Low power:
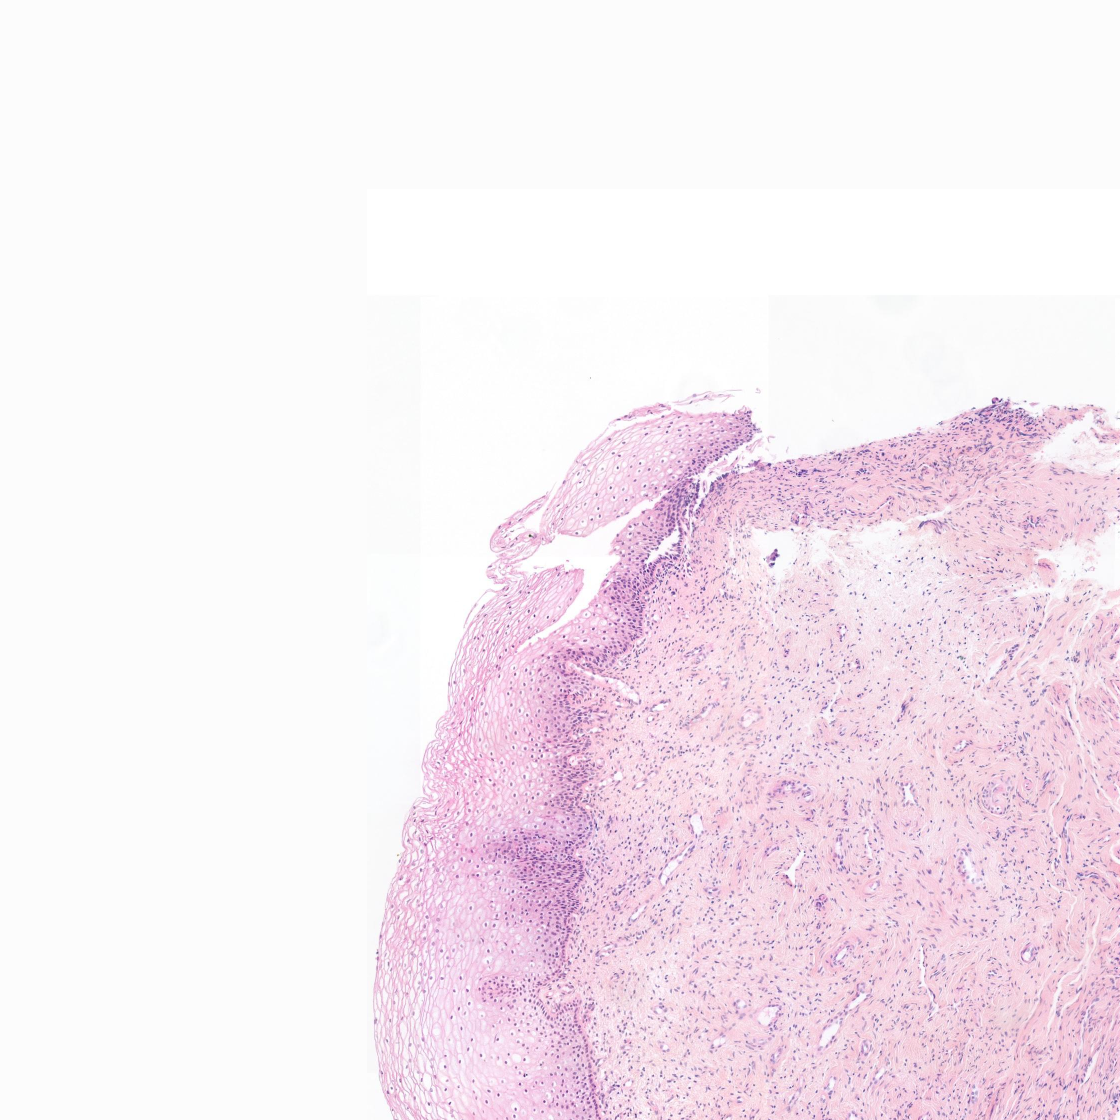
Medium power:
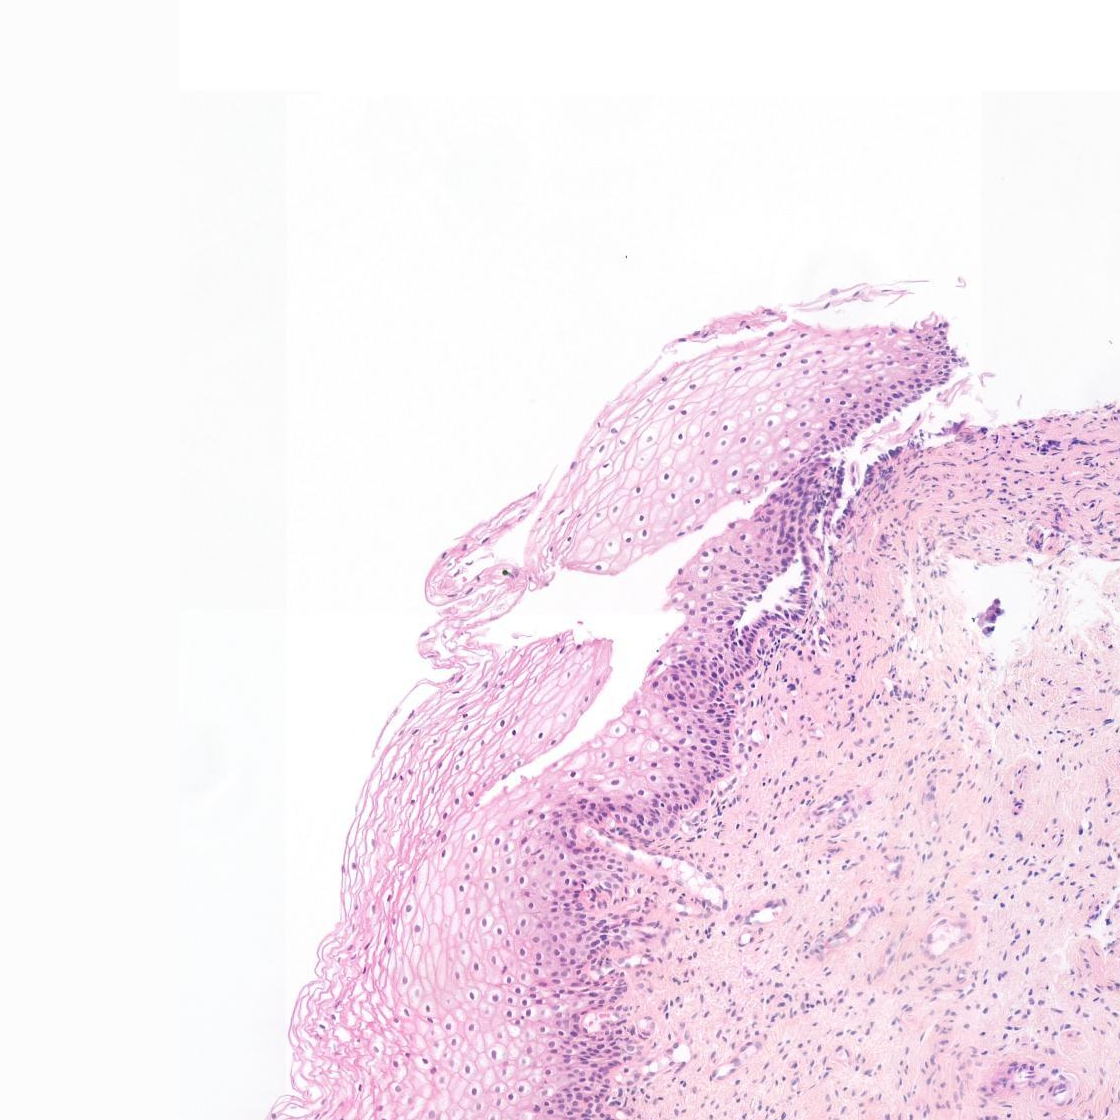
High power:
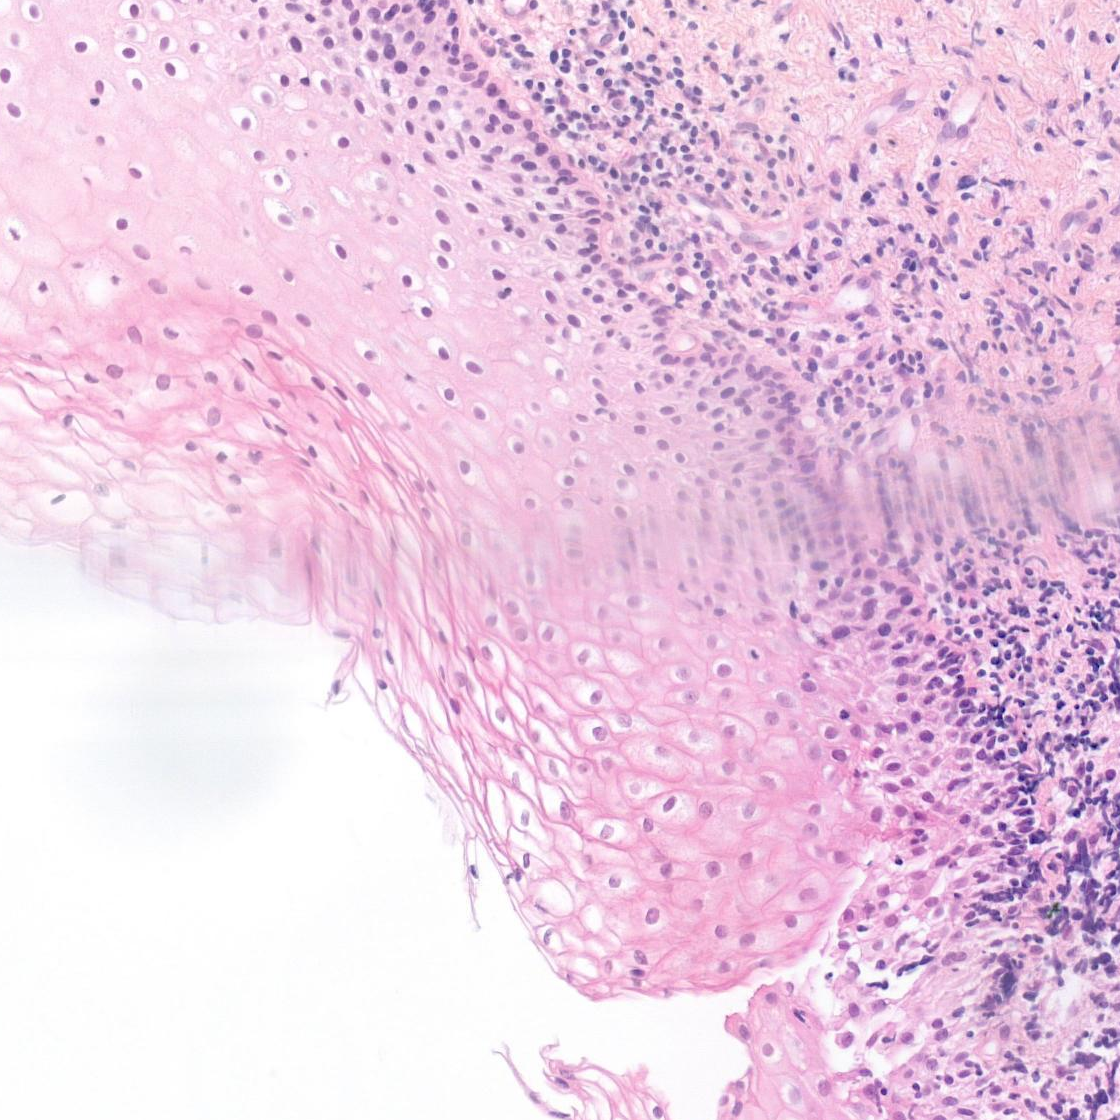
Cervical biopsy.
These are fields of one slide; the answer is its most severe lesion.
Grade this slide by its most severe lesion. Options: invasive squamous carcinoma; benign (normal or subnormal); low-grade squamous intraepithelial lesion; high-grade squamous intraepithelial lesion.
Benign (normal or subnormal).